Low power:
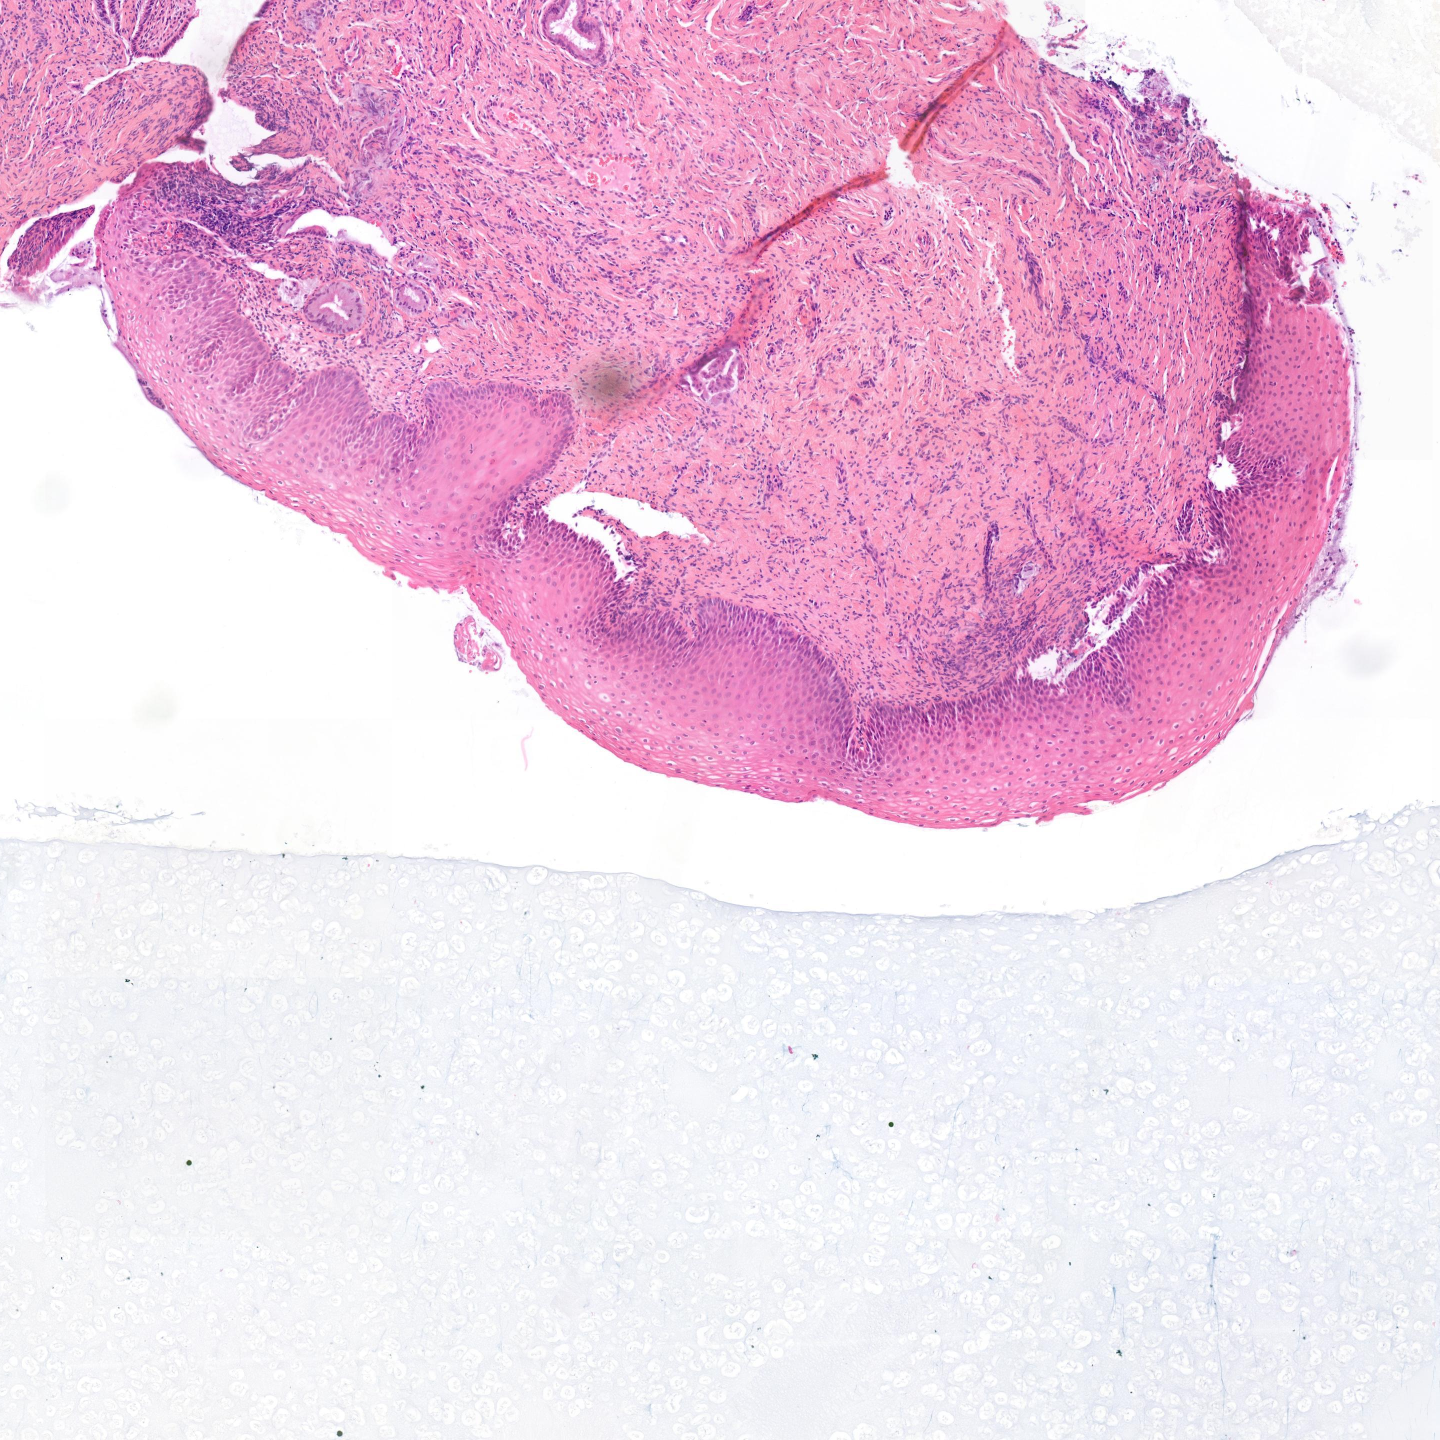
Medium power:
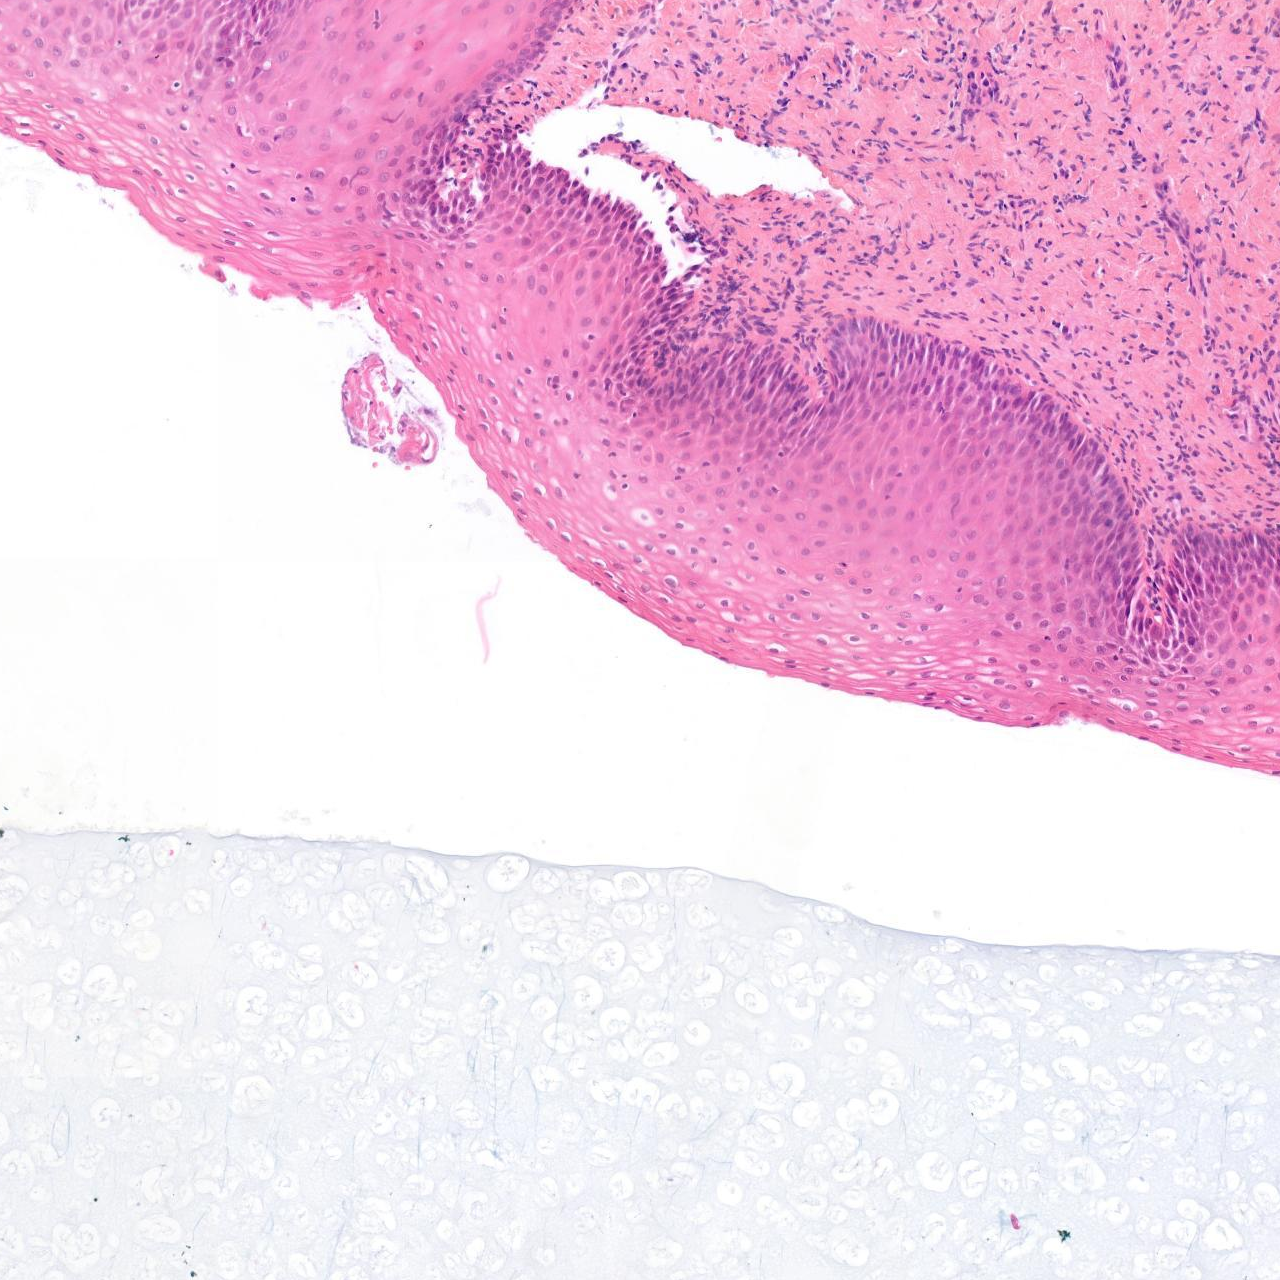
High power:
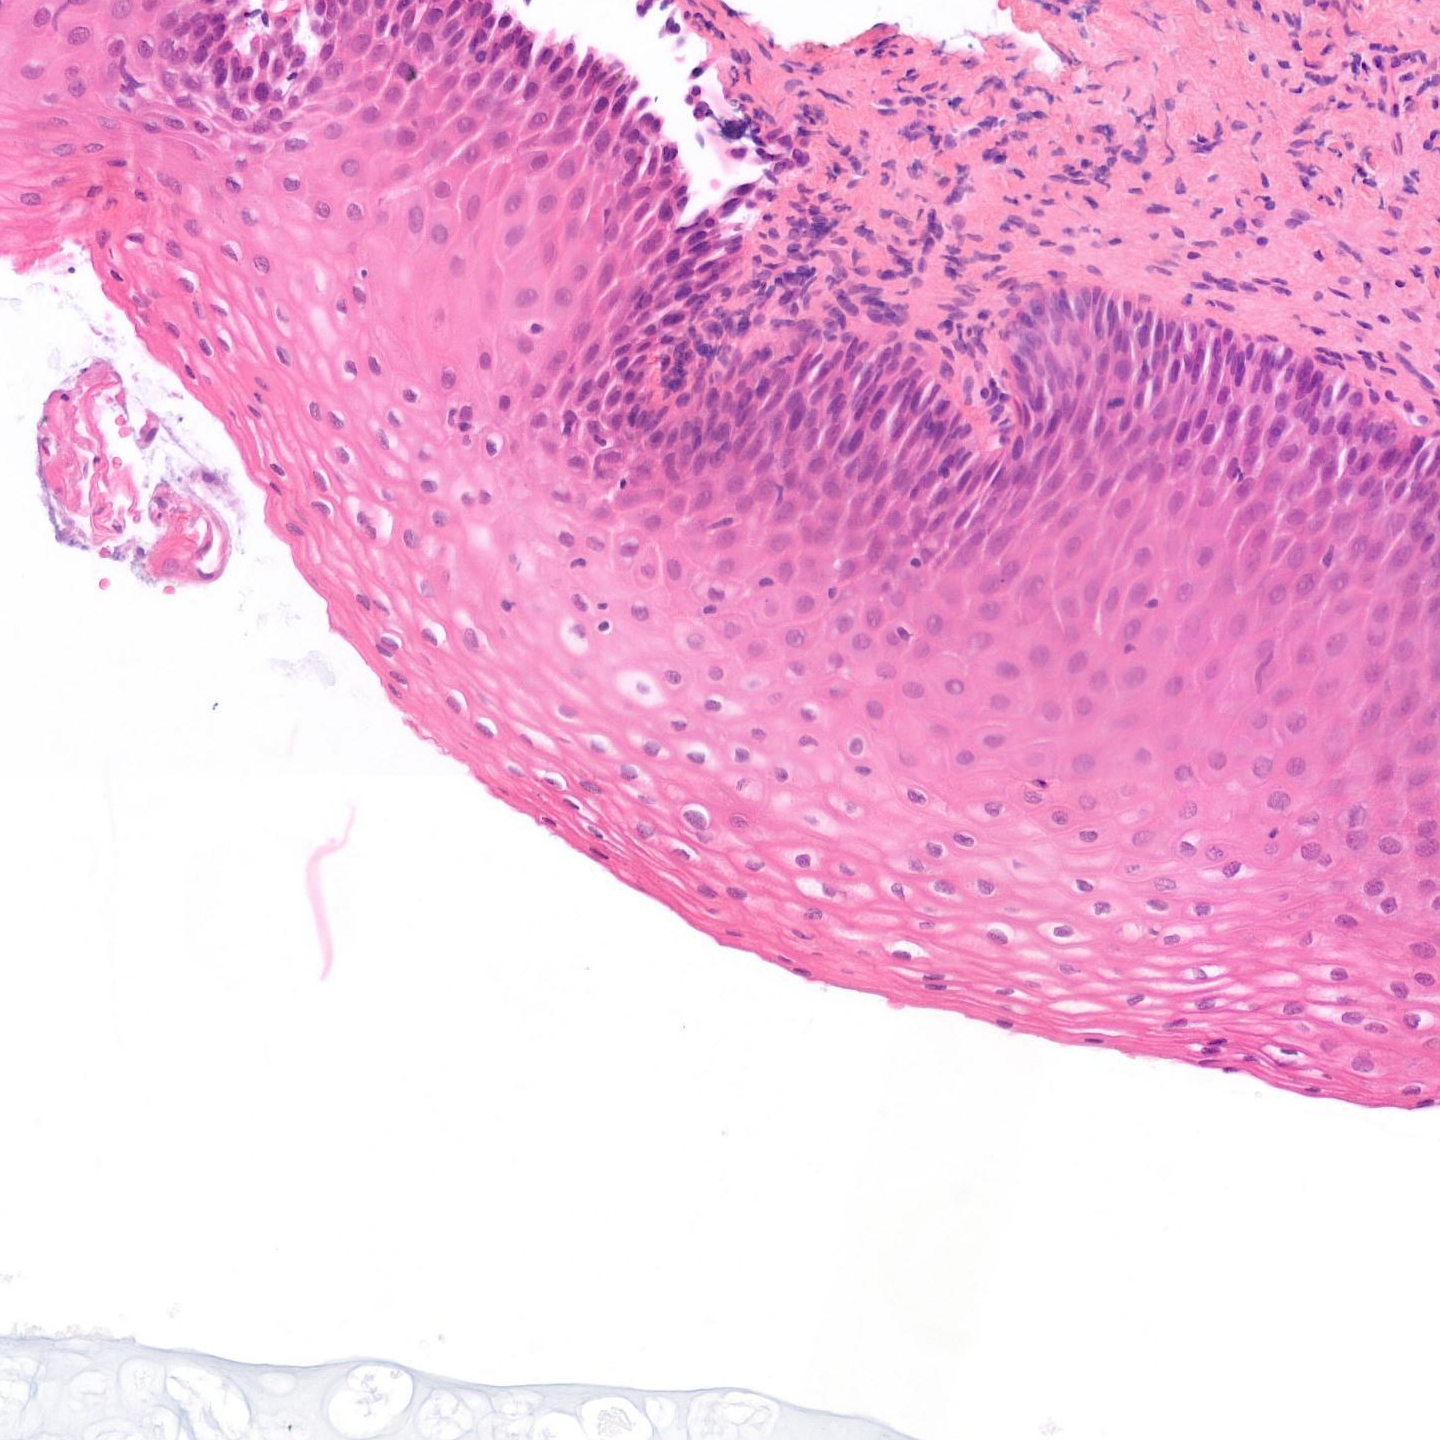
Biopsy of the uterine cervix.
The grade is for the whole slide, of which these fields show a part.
Low-grade squamous intraepithelial lesion.